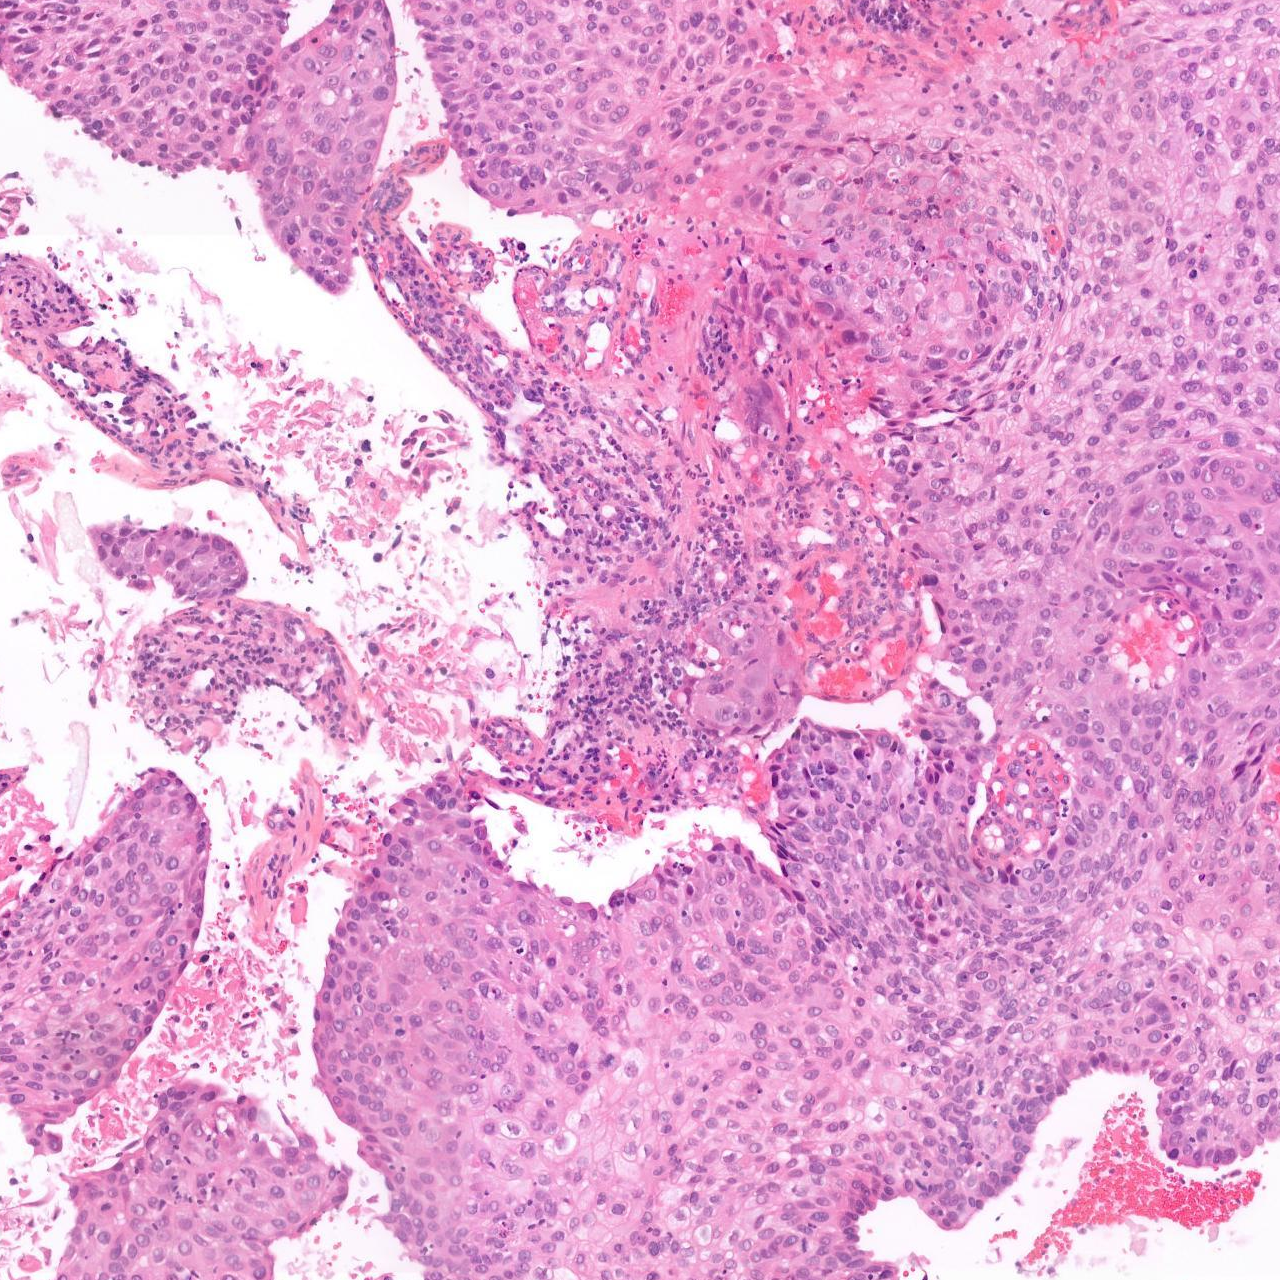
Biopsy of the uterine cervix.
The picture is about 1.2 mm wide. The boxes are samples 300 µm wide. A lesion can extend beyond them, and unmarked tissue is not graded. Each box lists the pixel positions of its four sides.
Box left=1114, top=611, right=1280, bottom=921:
Invasive squamous carcinoma.
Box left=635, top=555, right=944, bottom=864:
Invasive squamous carcinoma.
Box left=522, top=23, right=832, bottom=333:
Invasive squamous carcinoma.